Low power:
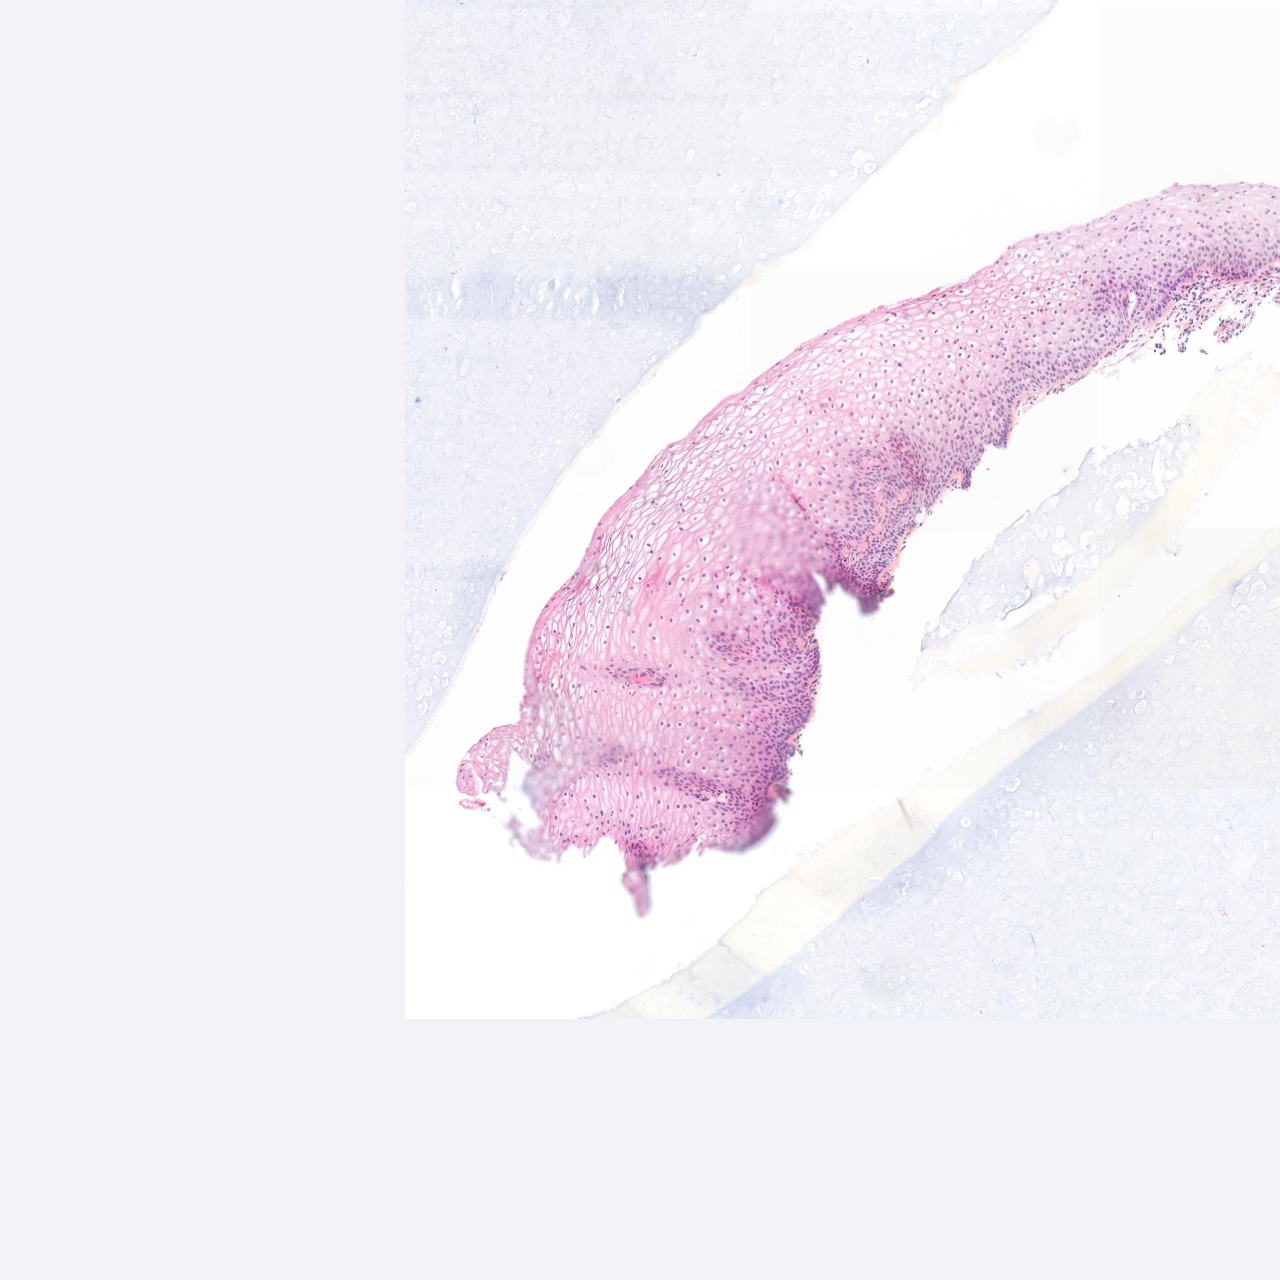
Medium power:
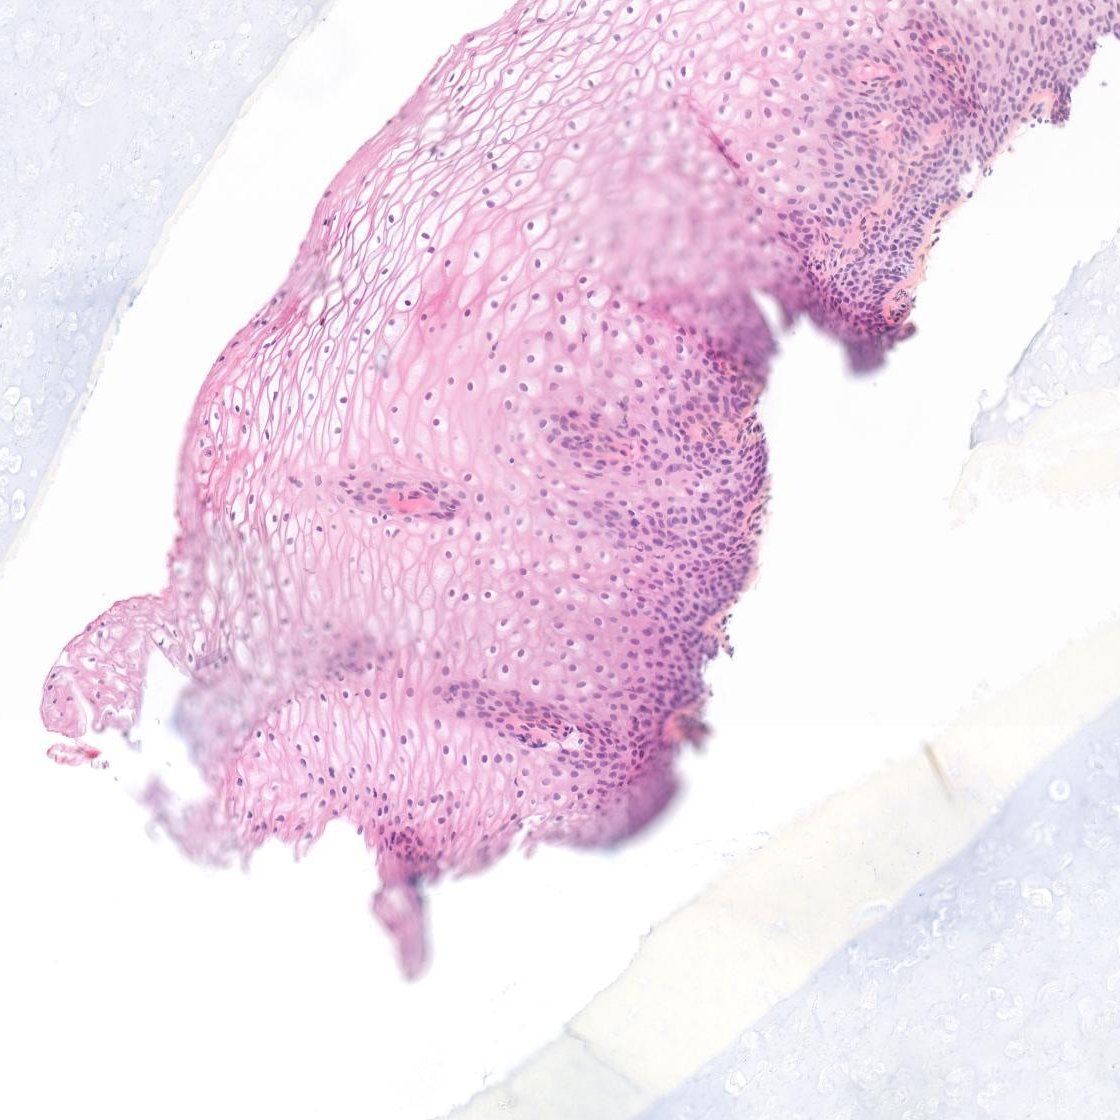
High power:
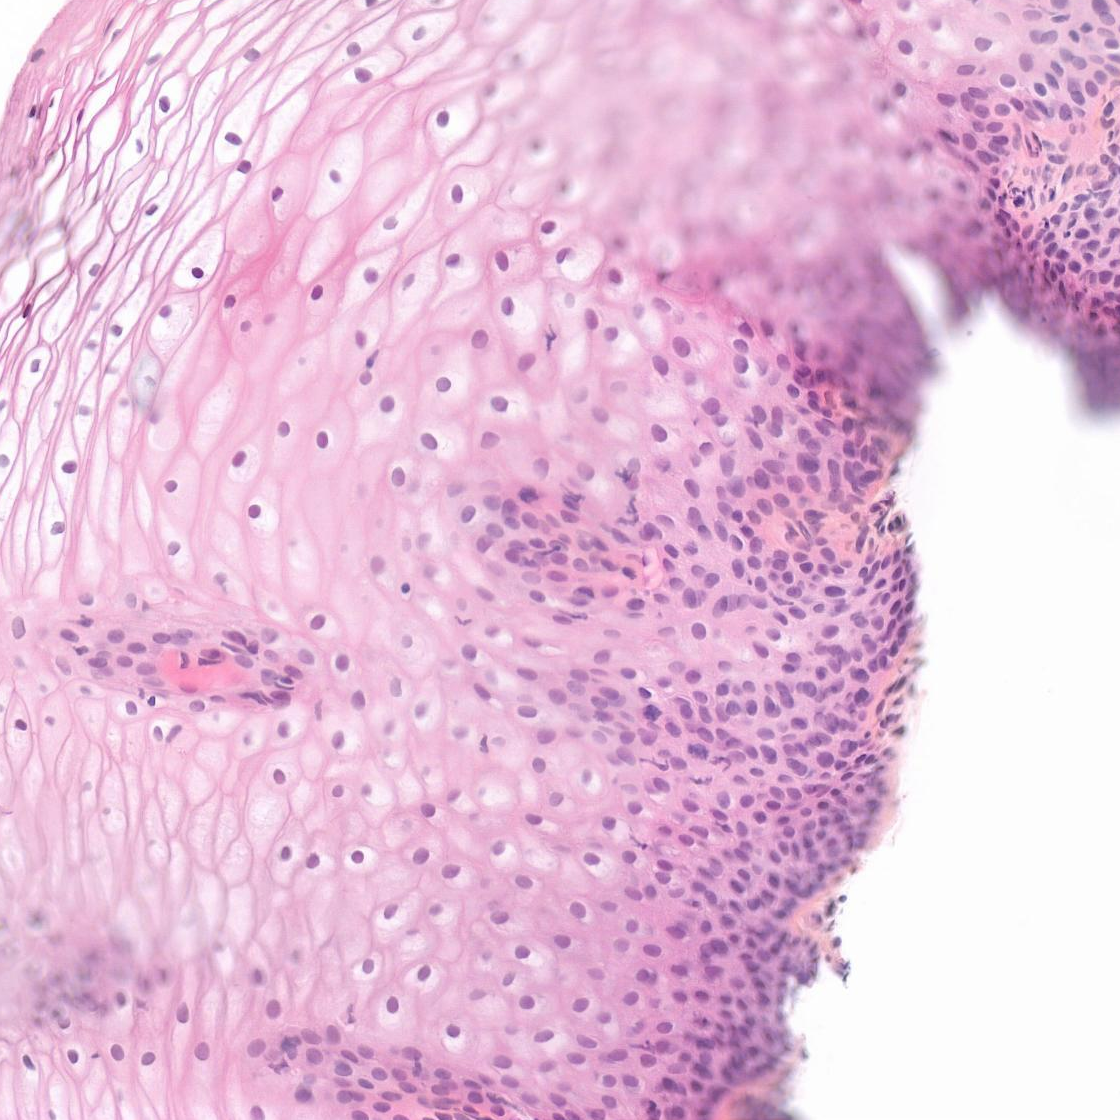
Biopsy of the uterine cervix.
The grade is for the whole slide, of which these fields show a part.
Most severe finding on the slide: benign.